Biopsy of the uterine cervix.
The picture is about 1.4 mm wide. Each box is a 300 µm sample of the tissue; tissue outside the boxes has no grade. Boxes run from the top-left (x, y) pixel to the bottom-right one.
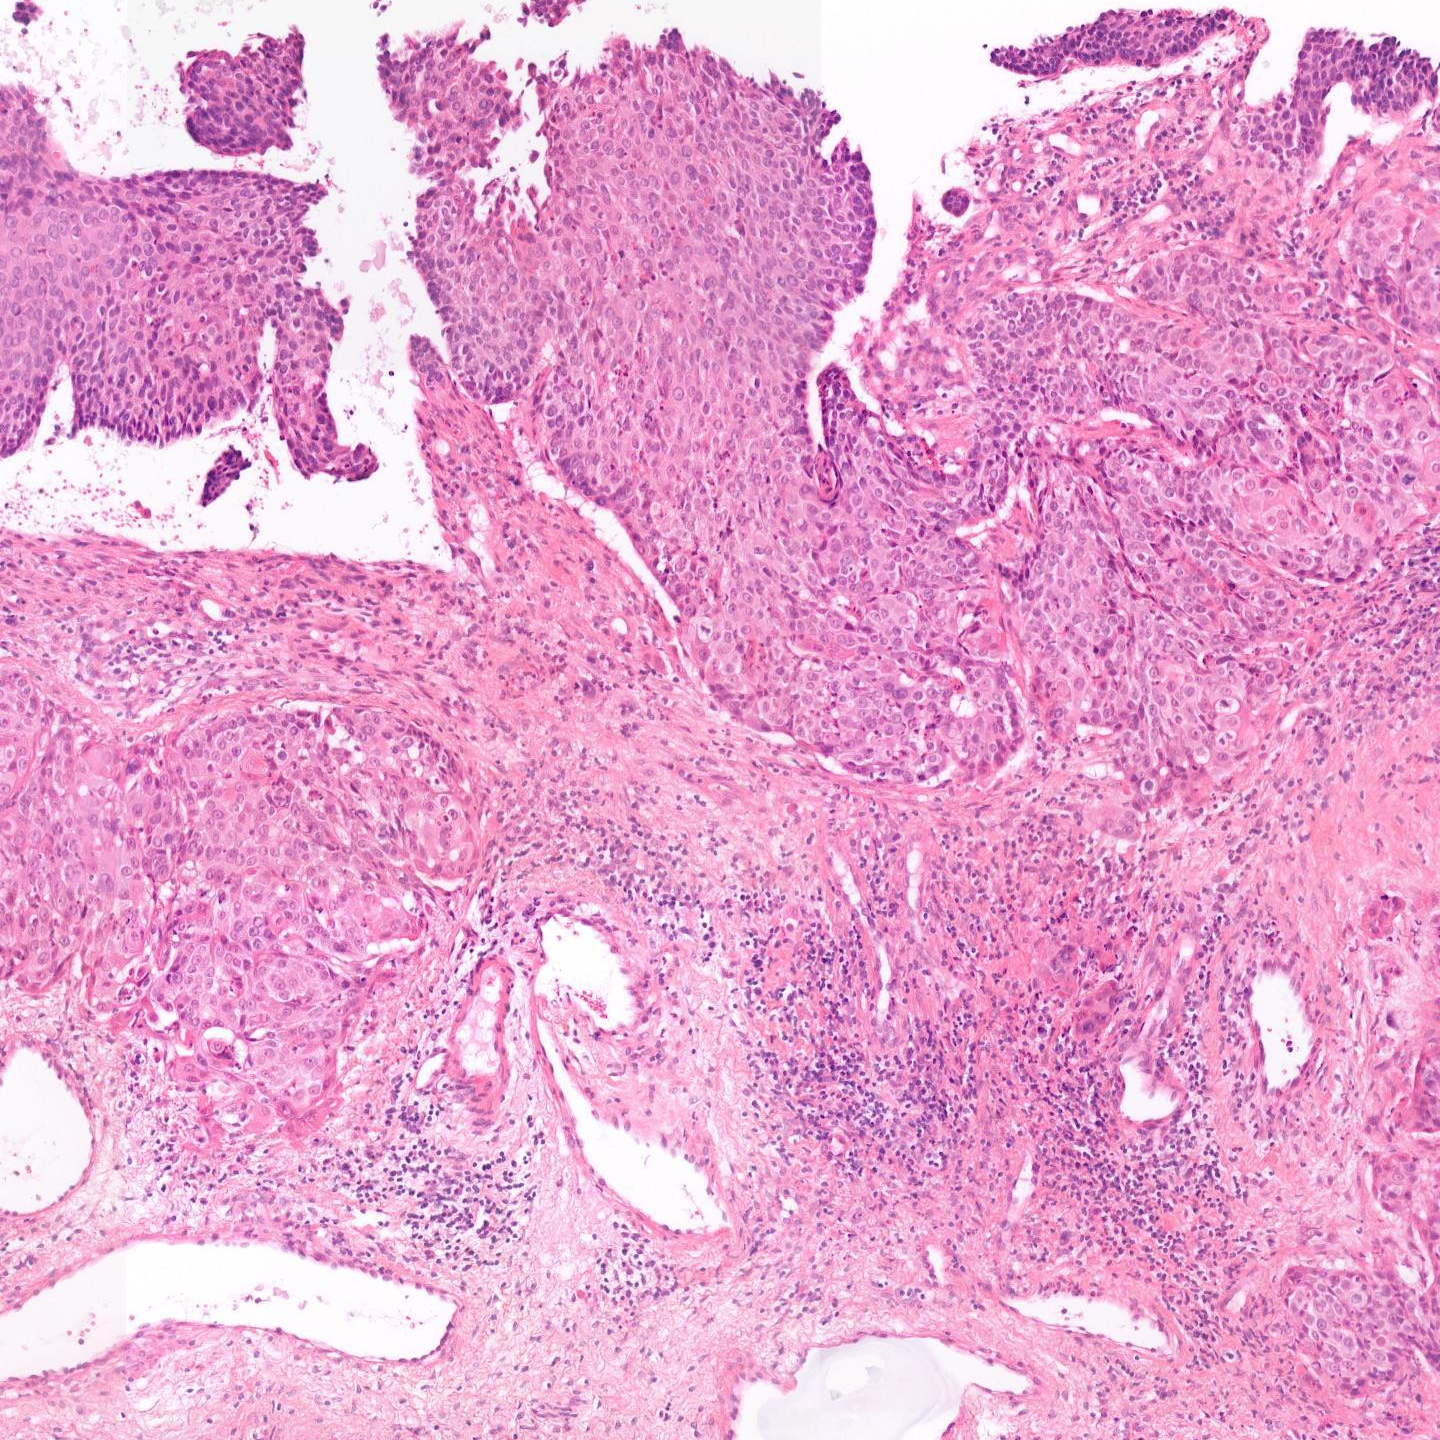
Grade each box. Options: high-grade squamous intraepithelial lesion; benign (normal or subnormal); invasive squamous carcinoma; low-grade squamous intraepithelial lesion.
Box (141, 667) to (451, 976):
Invasive squamous carcinoma.
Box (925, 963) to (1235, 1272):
Invasive squamous carcinoma.